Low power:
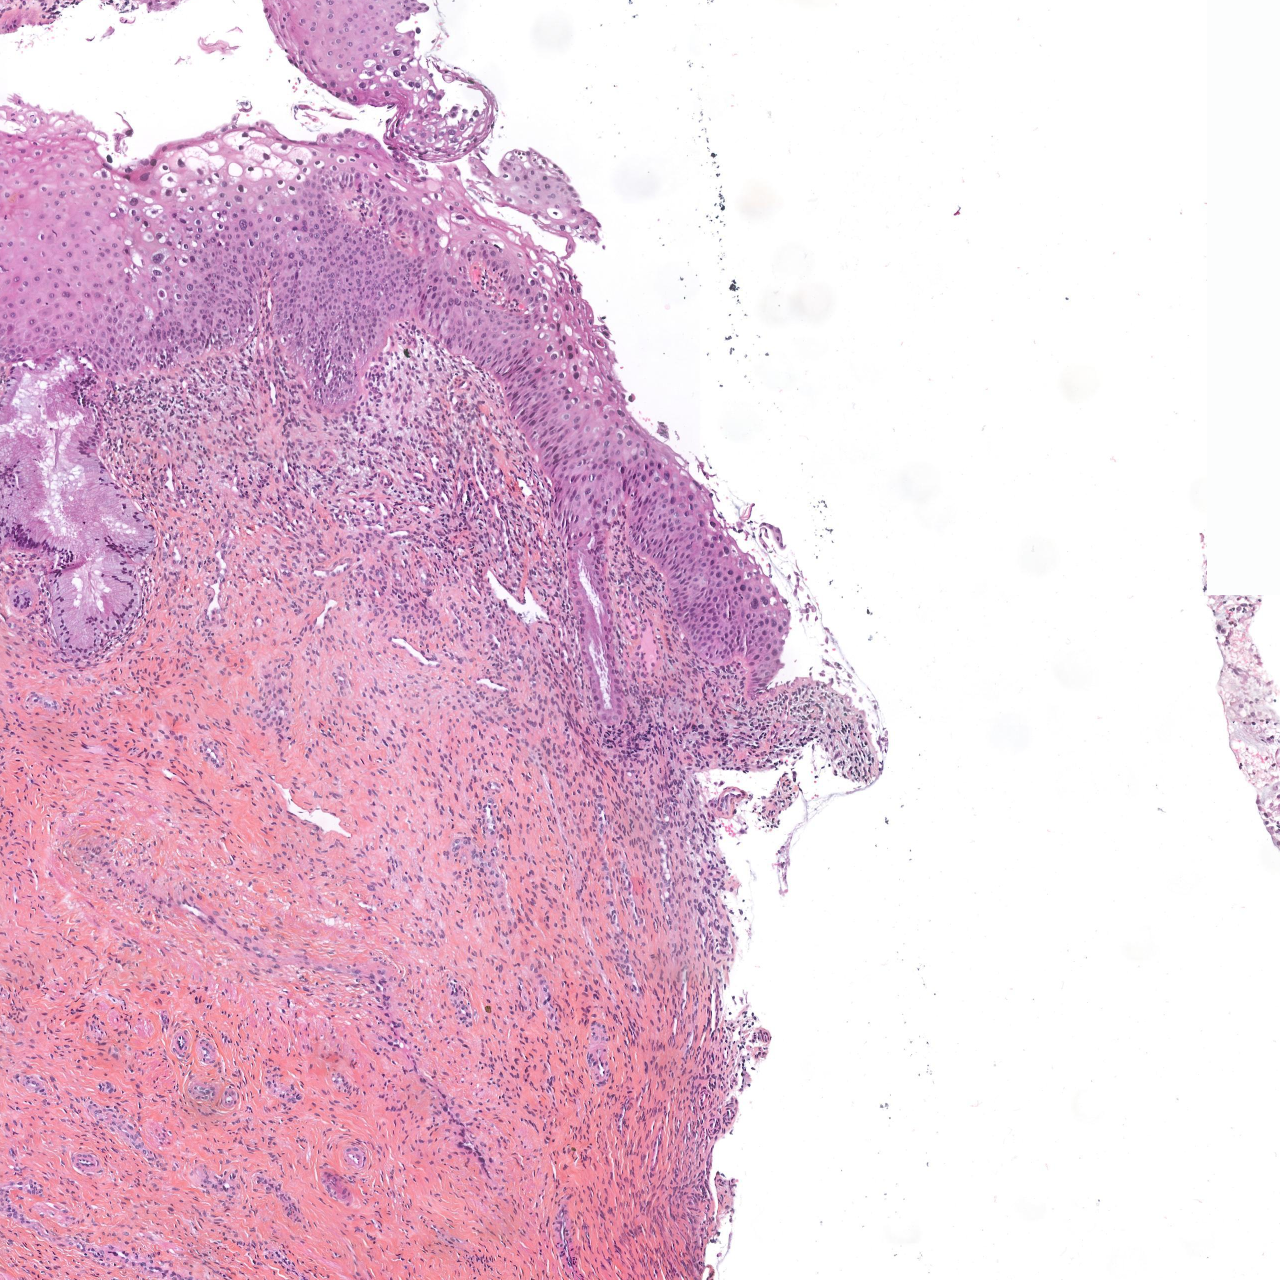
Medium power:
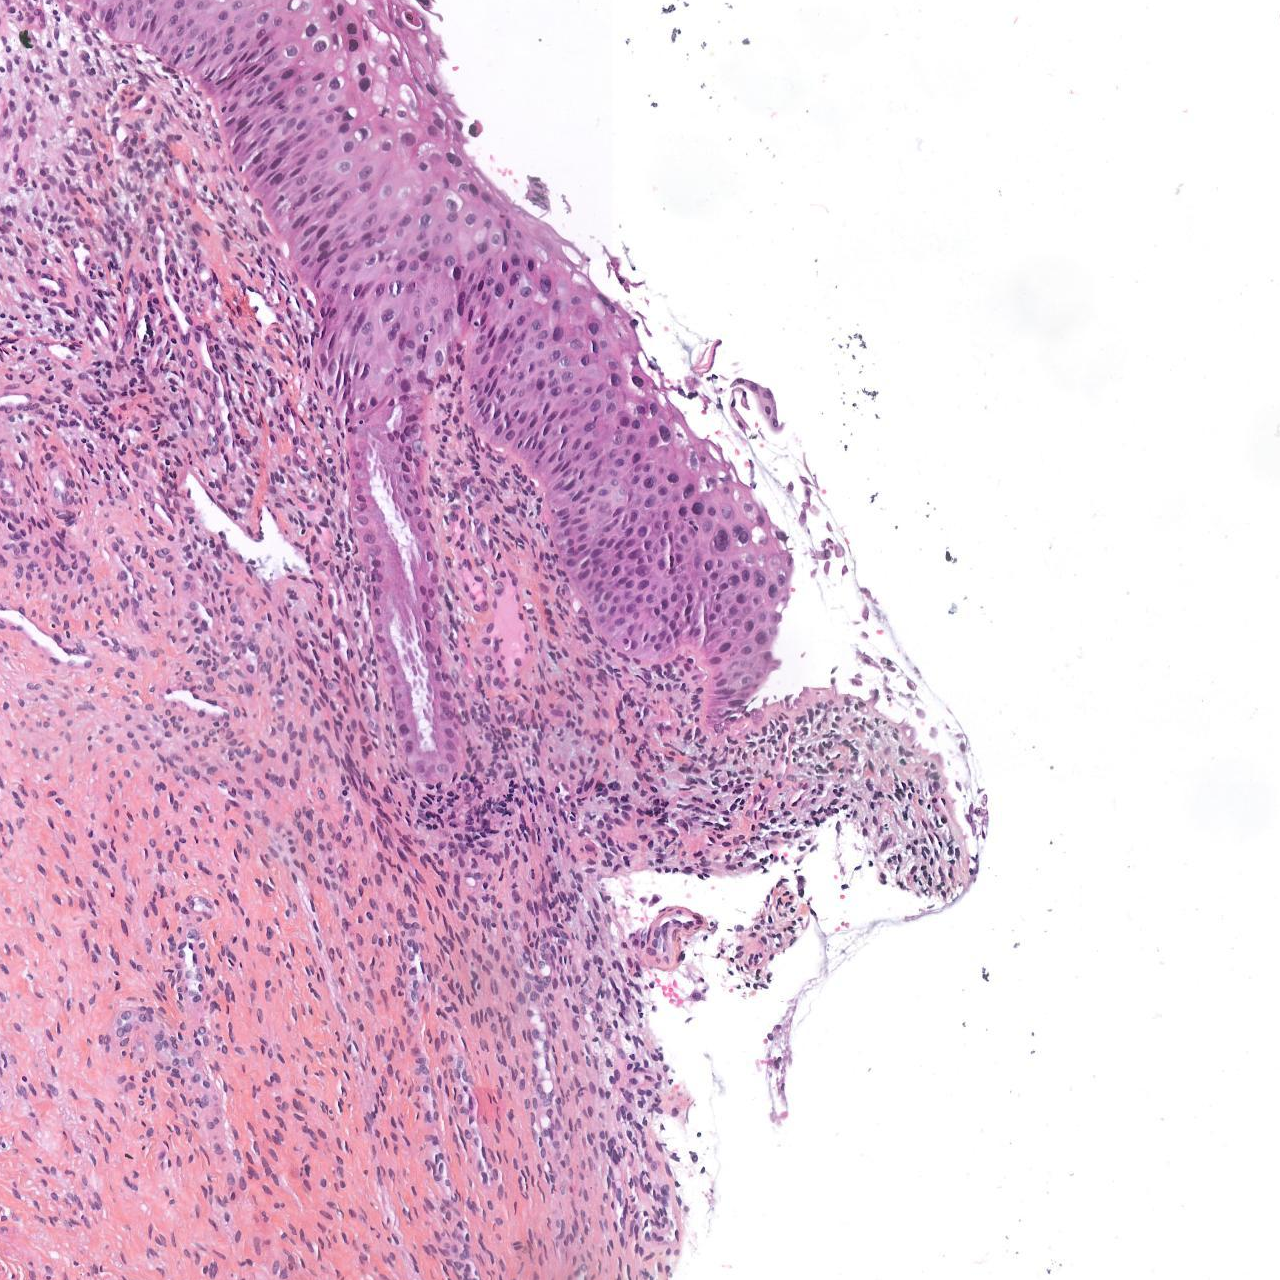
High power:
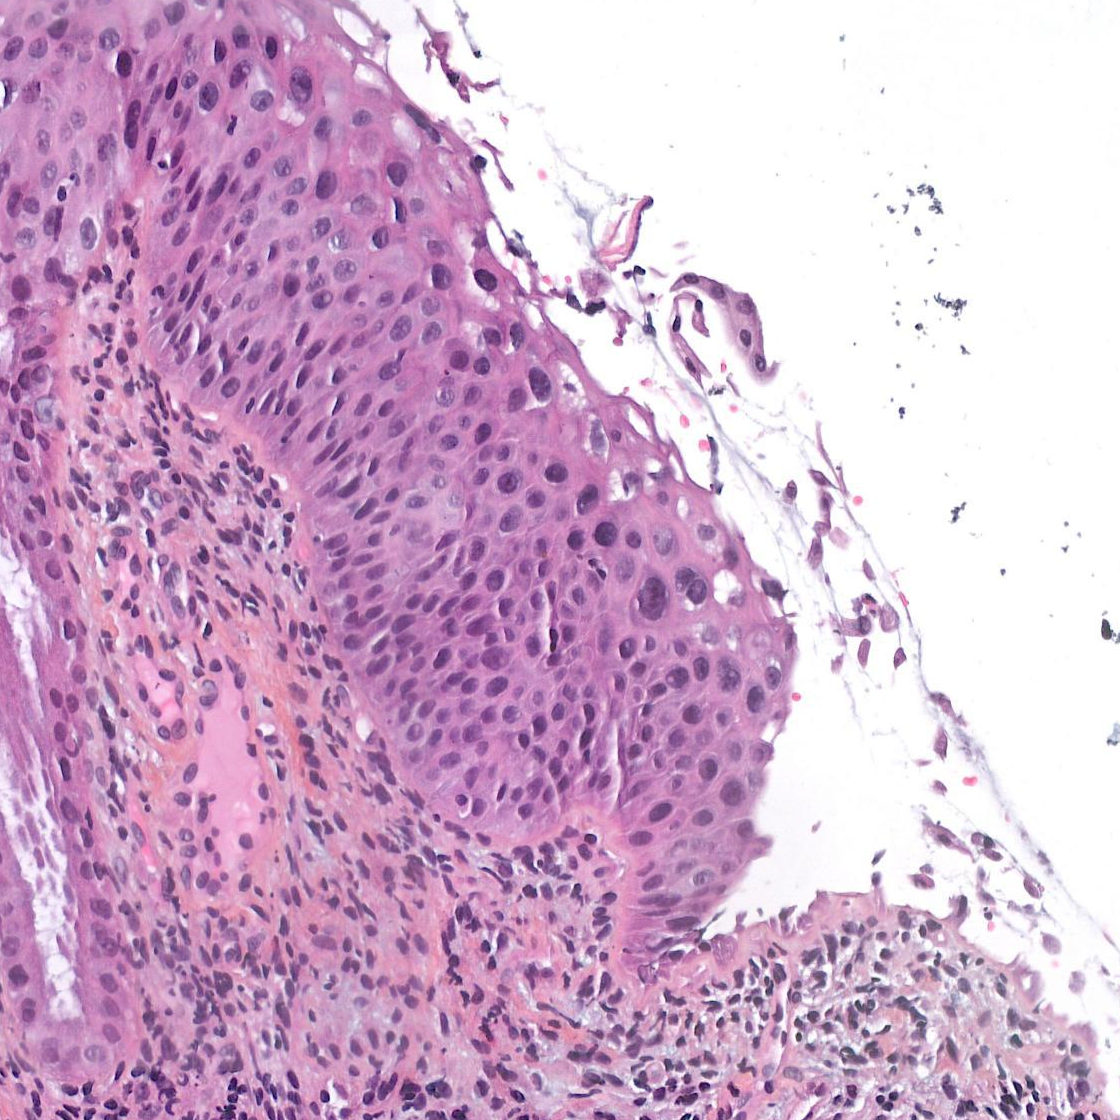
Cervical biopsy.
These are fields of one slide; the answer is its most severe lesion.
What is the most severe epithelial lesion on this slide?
HSIL (high-grade squamous intraepithelial lesion).